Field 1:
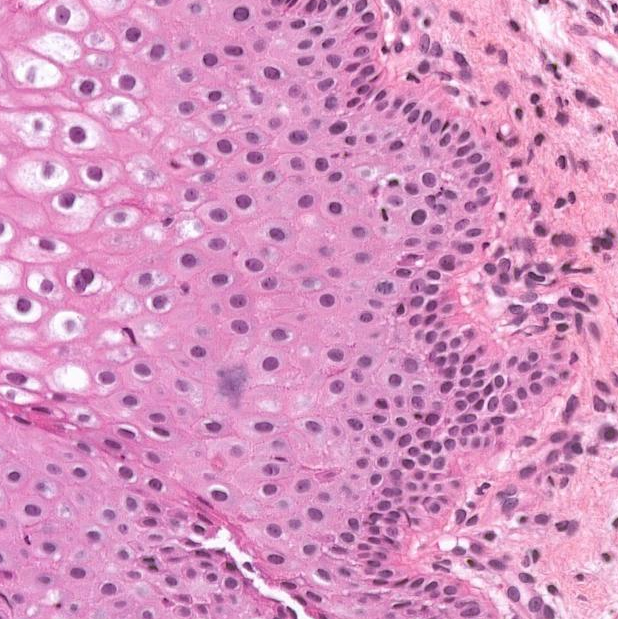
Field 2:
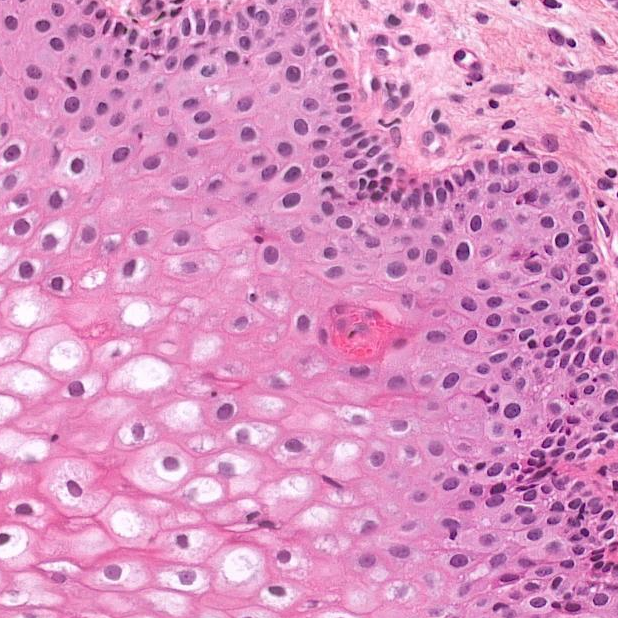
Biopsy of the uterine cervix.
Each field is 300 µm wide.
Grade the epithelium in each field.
Field 1: benign (normal or subnormal).
Field 2: benign (normal or subnormal).